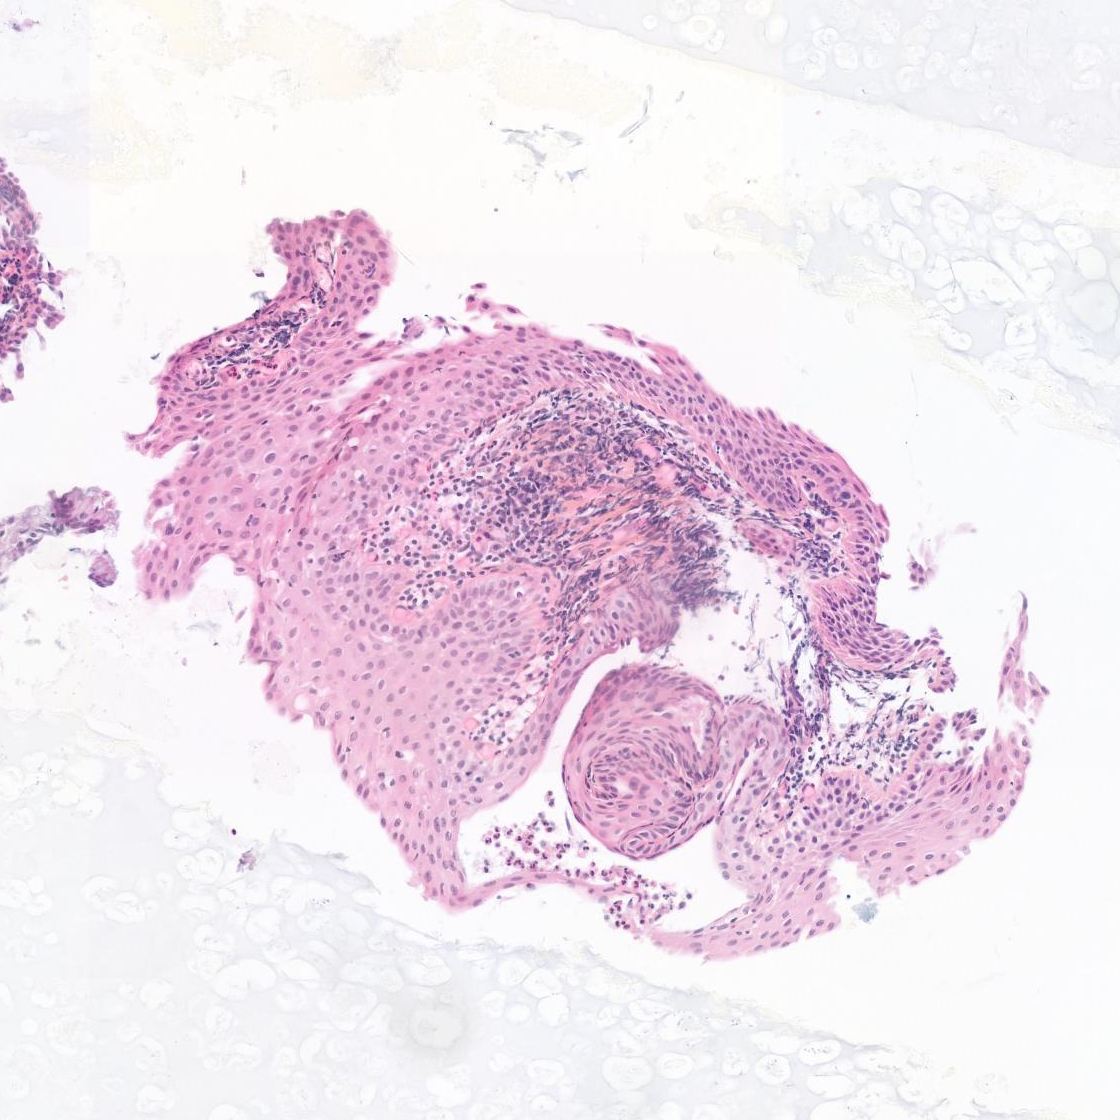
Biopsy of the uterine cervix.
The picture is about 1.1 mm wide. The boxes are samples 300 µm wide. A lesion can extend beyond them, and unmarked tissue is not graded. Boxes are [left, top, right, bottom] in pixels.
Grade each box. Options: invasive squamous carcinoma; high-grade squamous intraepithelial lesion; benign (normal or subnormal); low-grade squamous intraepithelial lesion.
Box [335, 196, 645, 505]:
Low-grade squamous intraepithelial lesion.
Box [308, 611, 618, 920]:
Low-grade squamous intraepithelial lesion.
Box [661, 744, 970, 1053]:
Benign (normal or subnormal).
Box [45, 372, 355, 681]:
Low-grade squamous intraepithelial lesion.
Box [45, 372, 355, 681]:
Low-grade squamous intraepithelial lesion.
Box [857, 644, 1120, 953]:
Benign (normal or subnormal).